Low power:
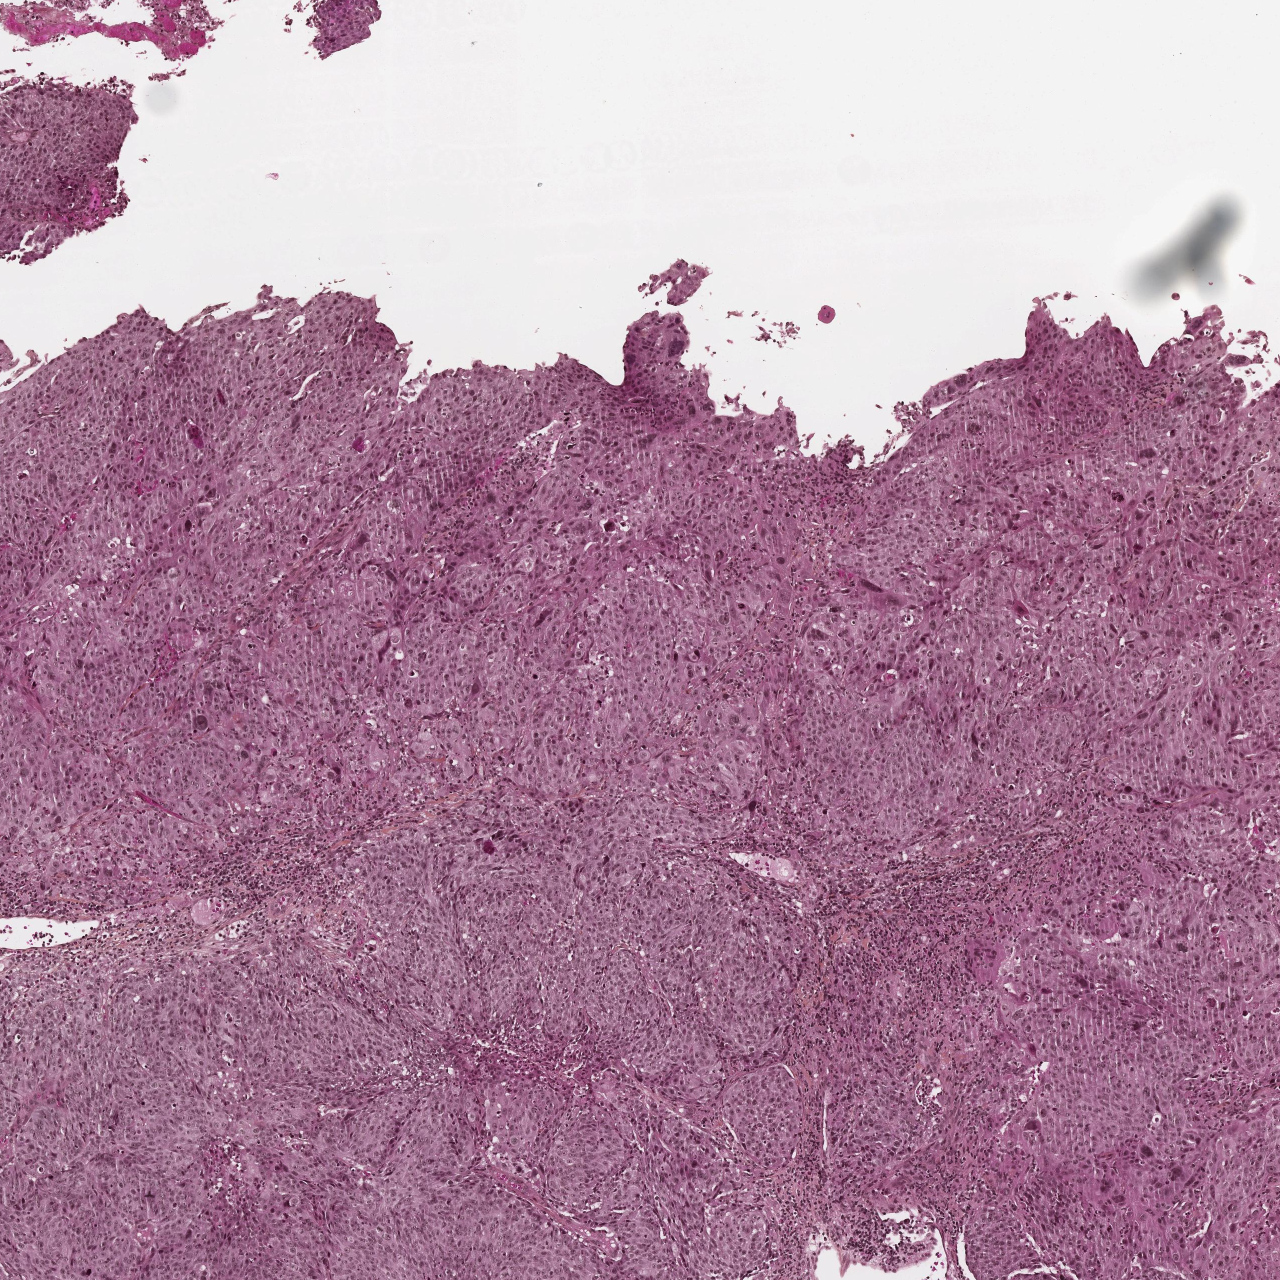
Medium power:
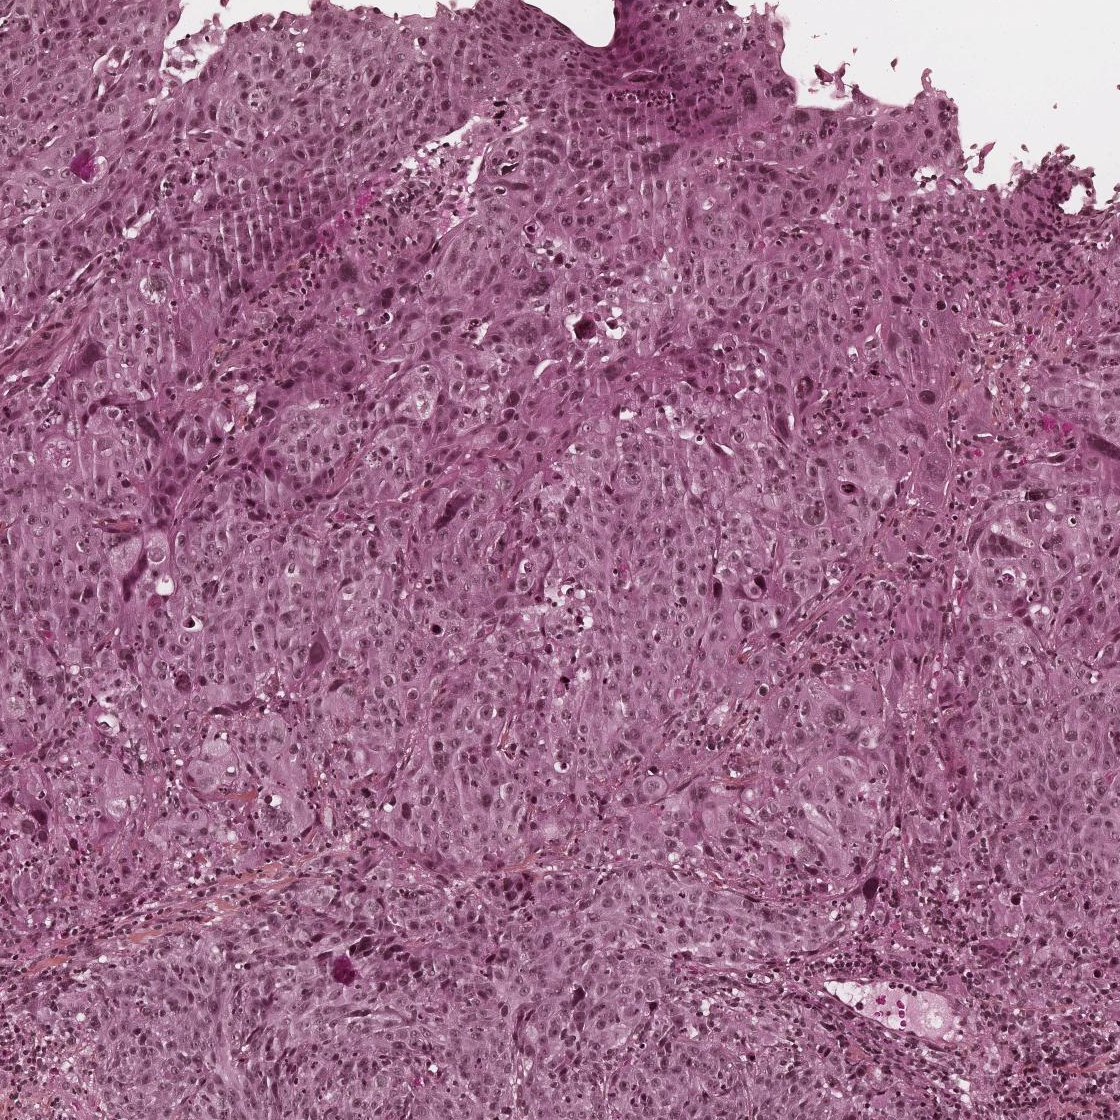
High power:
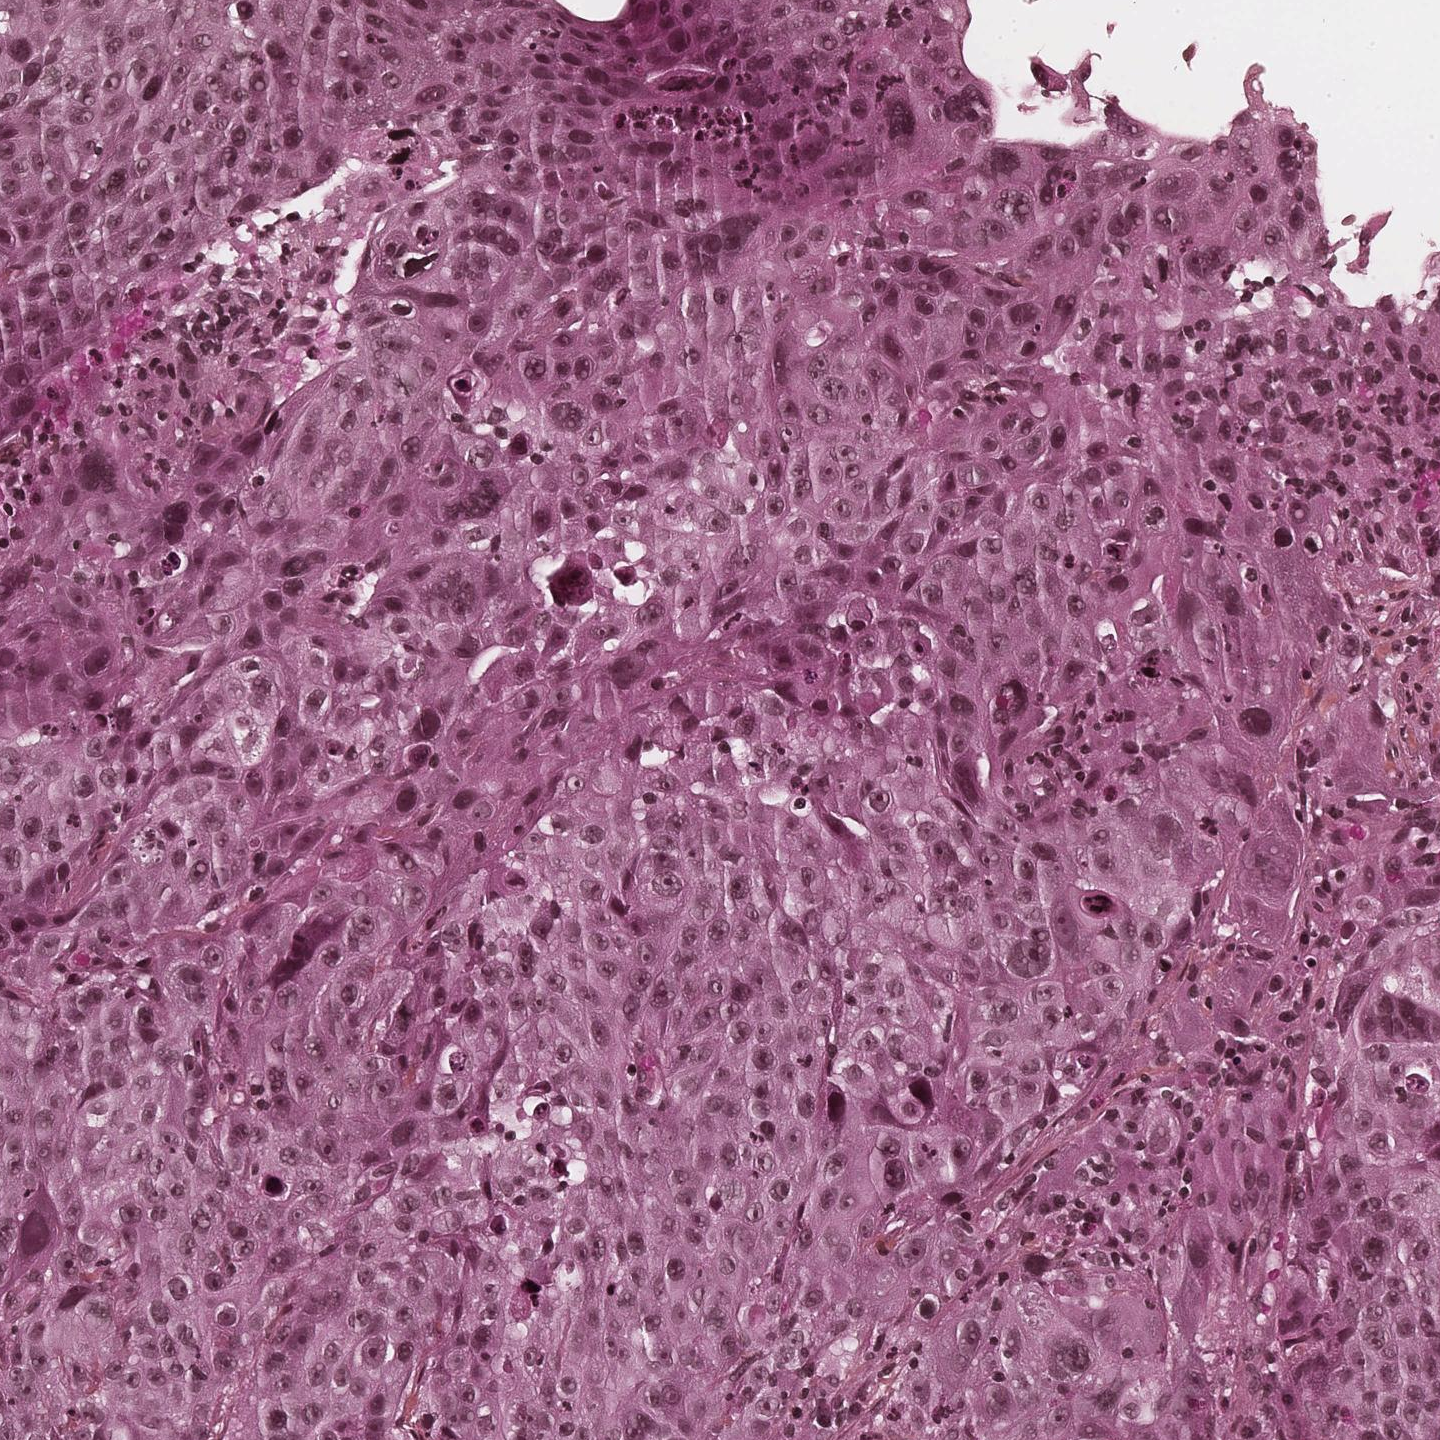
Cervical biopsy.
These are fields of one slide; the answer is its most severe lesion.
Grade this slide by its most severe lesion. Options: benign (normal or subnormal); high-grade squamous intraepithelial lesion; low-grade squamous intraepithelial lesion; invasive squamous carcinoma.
Invasive squamous carcinoma.